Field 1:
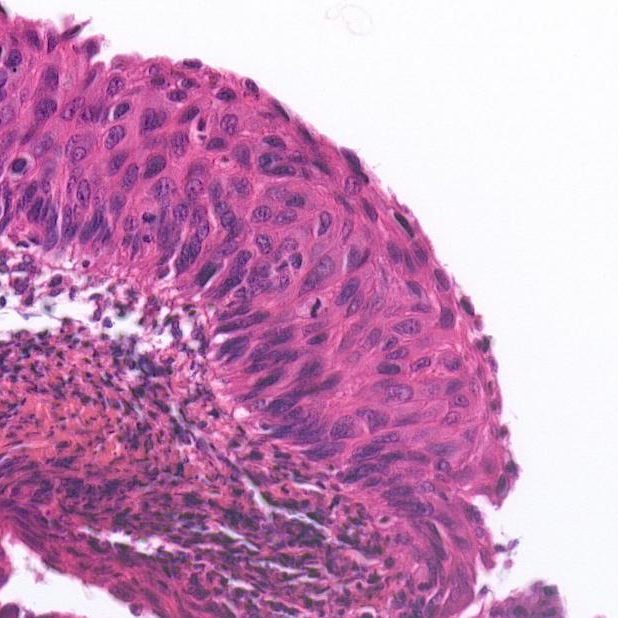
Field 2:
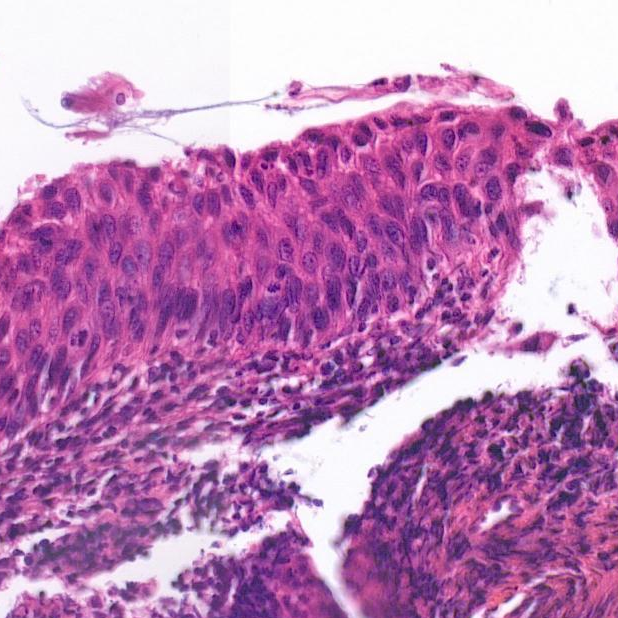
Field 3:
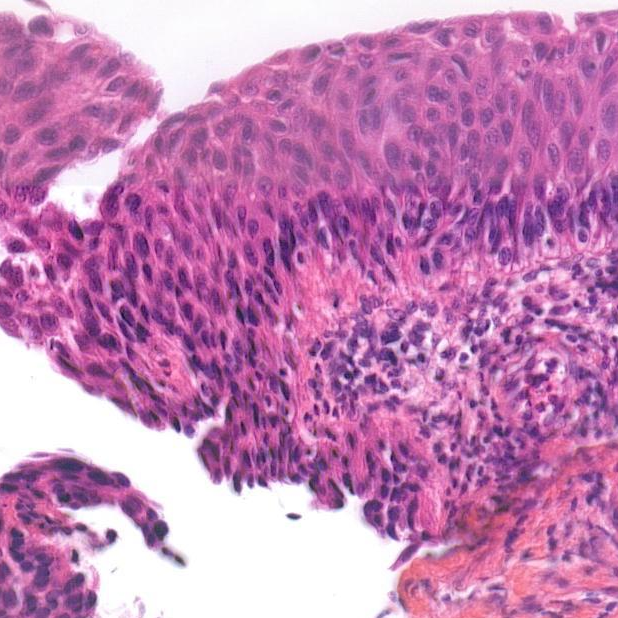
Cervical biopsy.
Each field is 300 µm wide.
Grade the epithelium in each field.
Field 1: HSIL (high-grade squamous intraepithelial lesion).
Field 2: HSIL (high-grade squamous intraepithelial lesion).
Field 3: HSIL (high-grade squamous intraepithelial lesion).